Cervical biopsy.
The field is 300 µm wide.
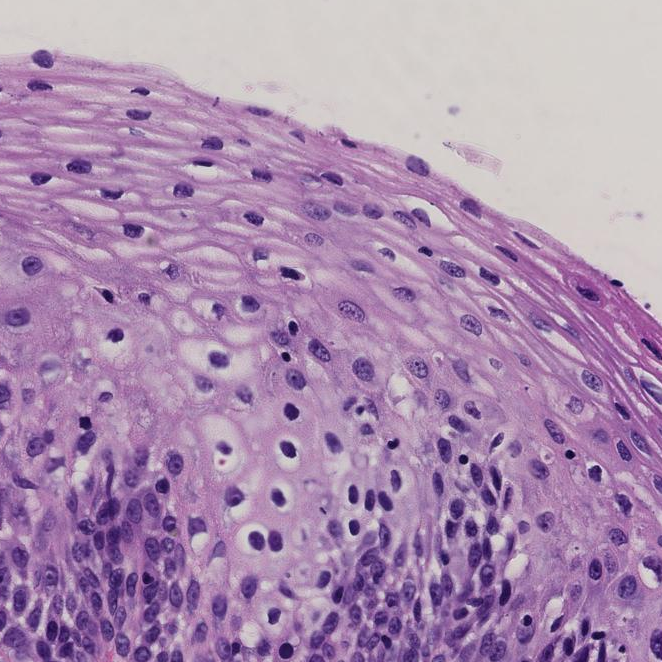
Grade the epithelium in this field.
Low-grade squamous intraepithelial lesion.